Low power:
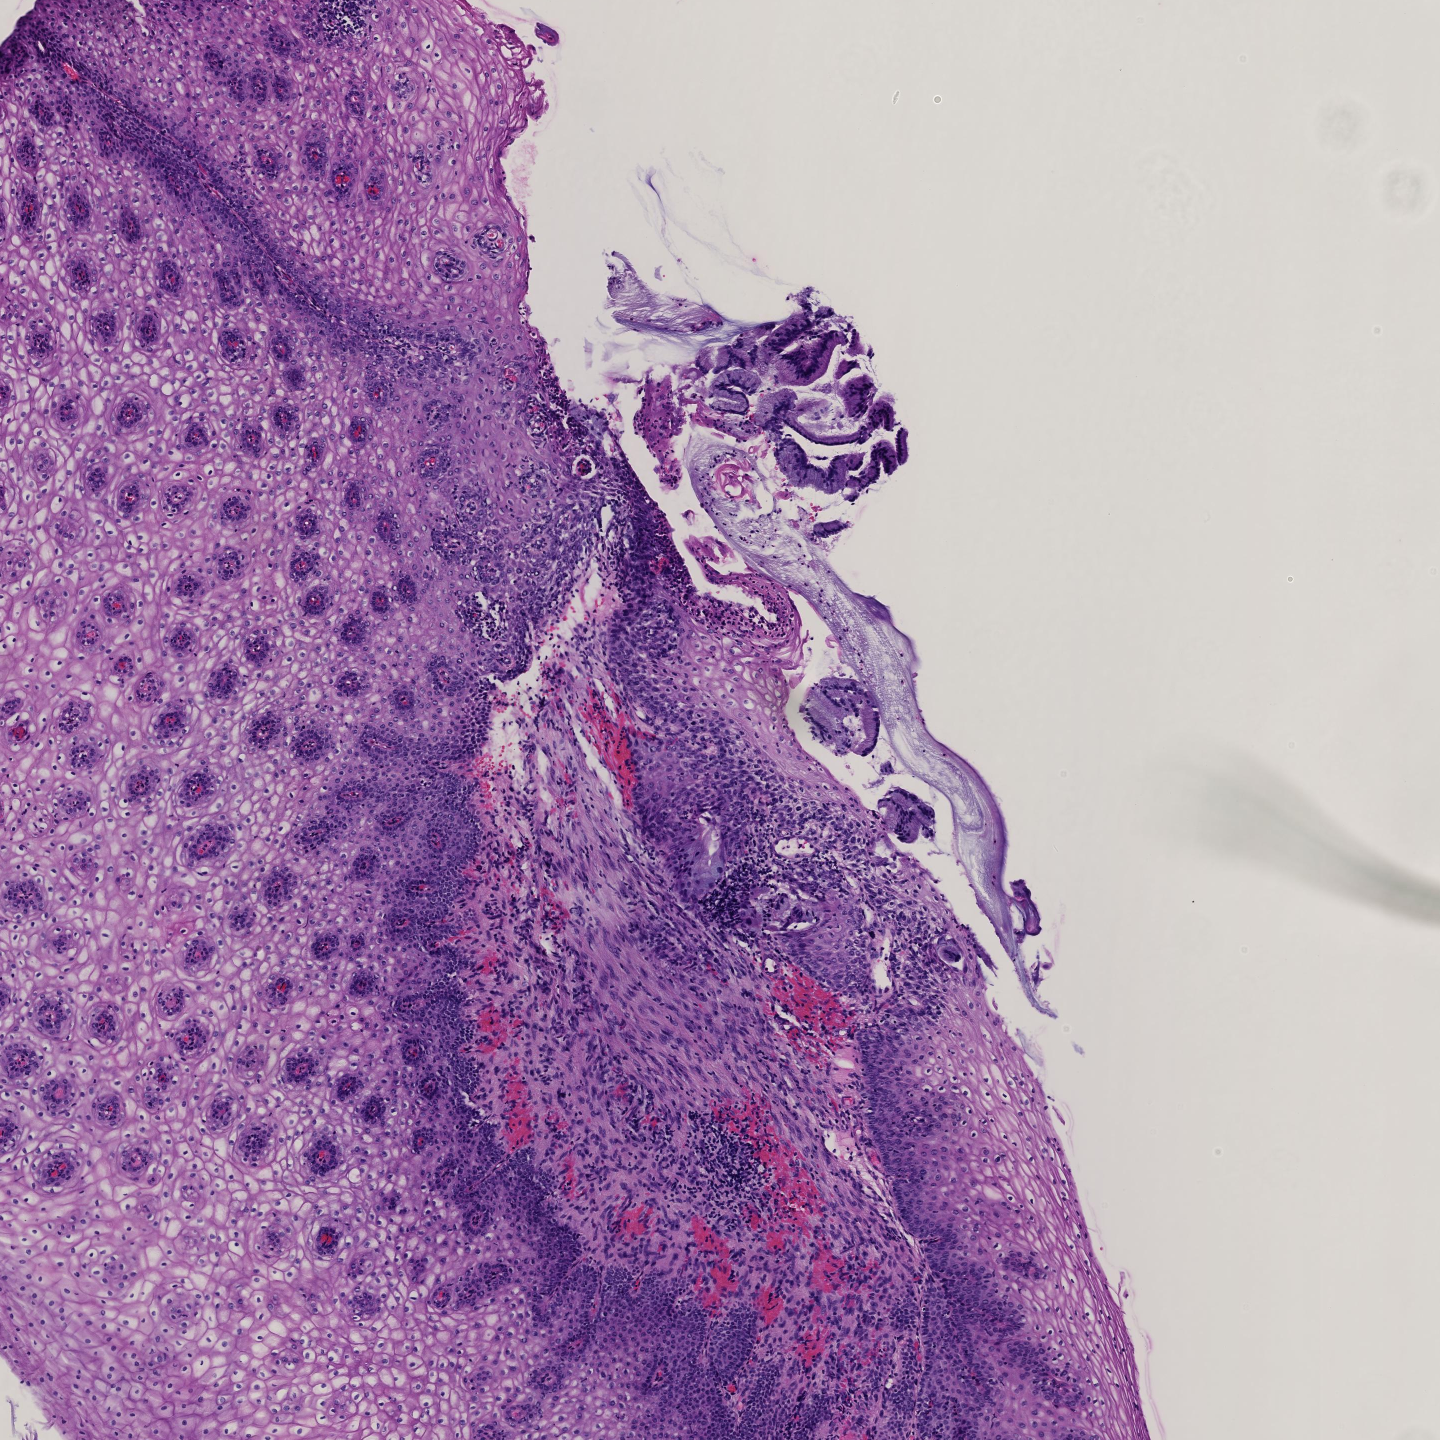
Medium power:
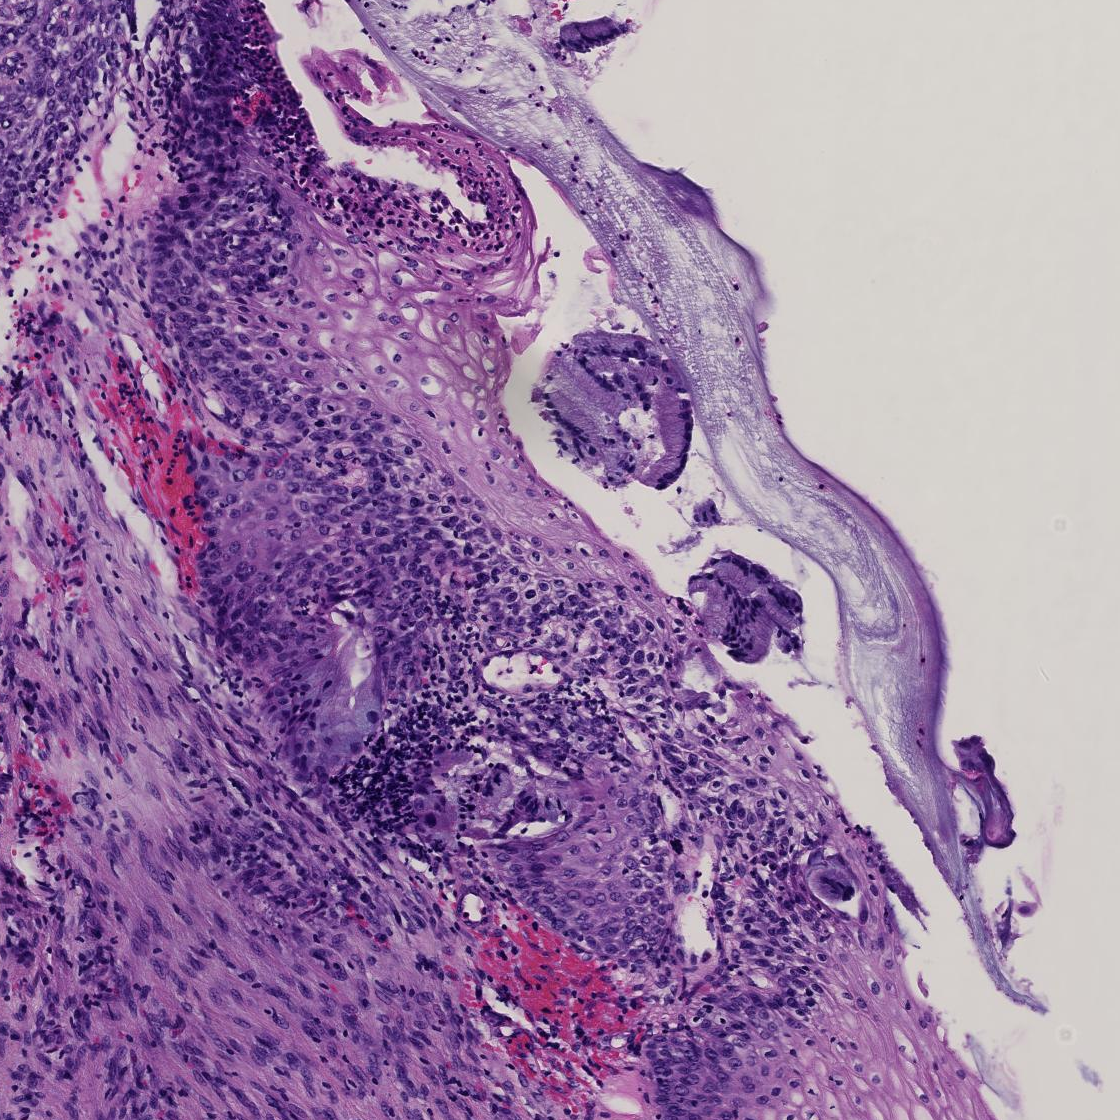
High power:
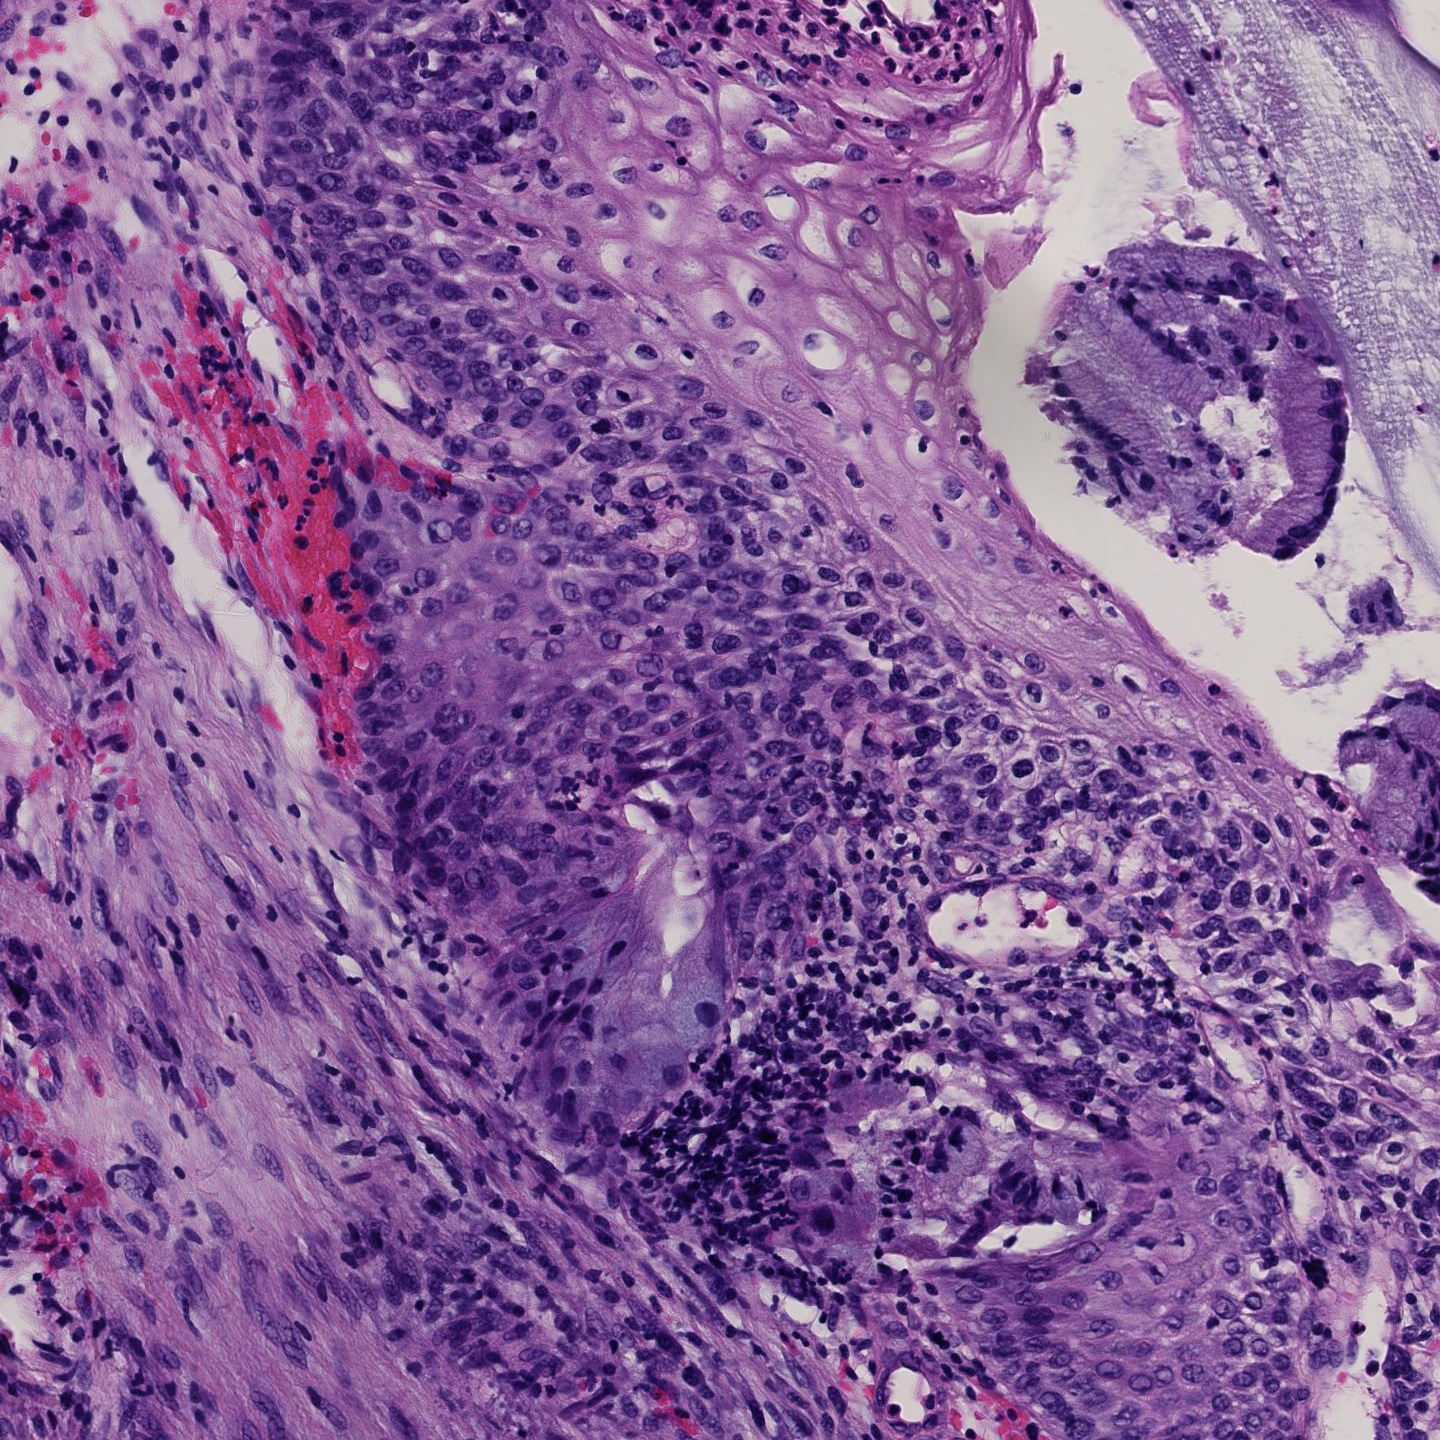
Cervical biopsy.
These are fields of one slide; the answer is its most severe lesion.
LSIL (low-grade squamous intraepithelial lesion).